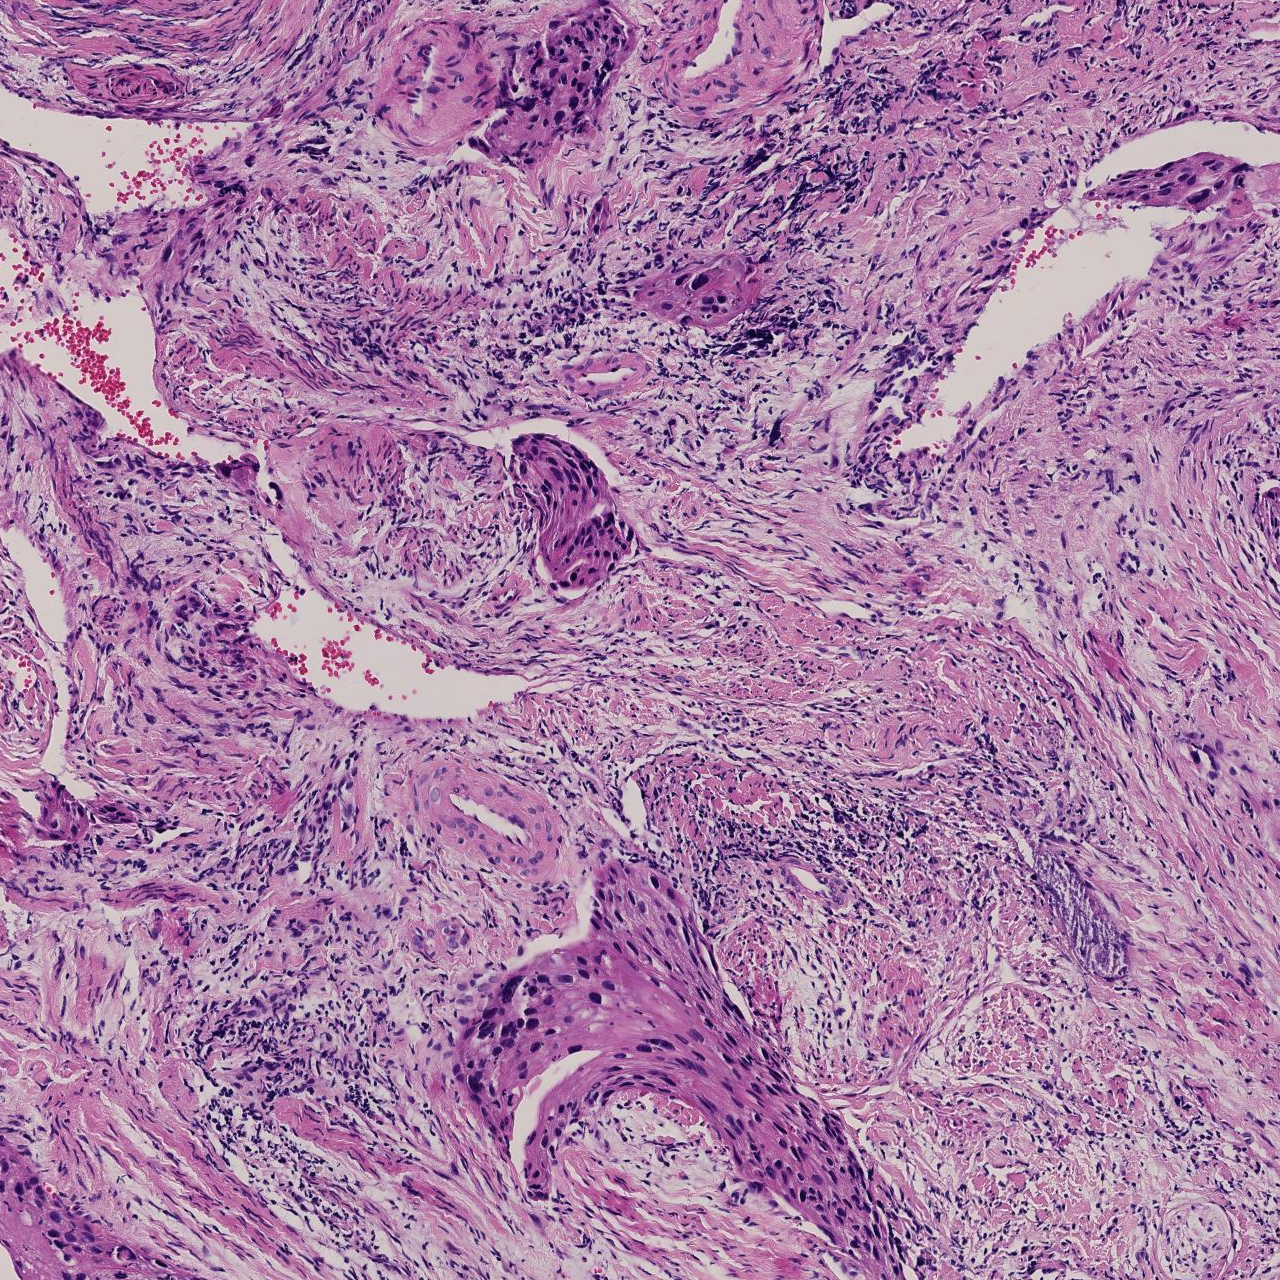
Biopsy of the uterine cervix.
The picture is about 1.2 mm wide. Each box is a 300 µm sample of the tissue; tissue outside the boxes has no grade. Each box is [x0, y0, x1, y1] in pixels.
Invasive squamous carcinoma: [541, 130, 872, 461]; [585, 903, 917, 1234]